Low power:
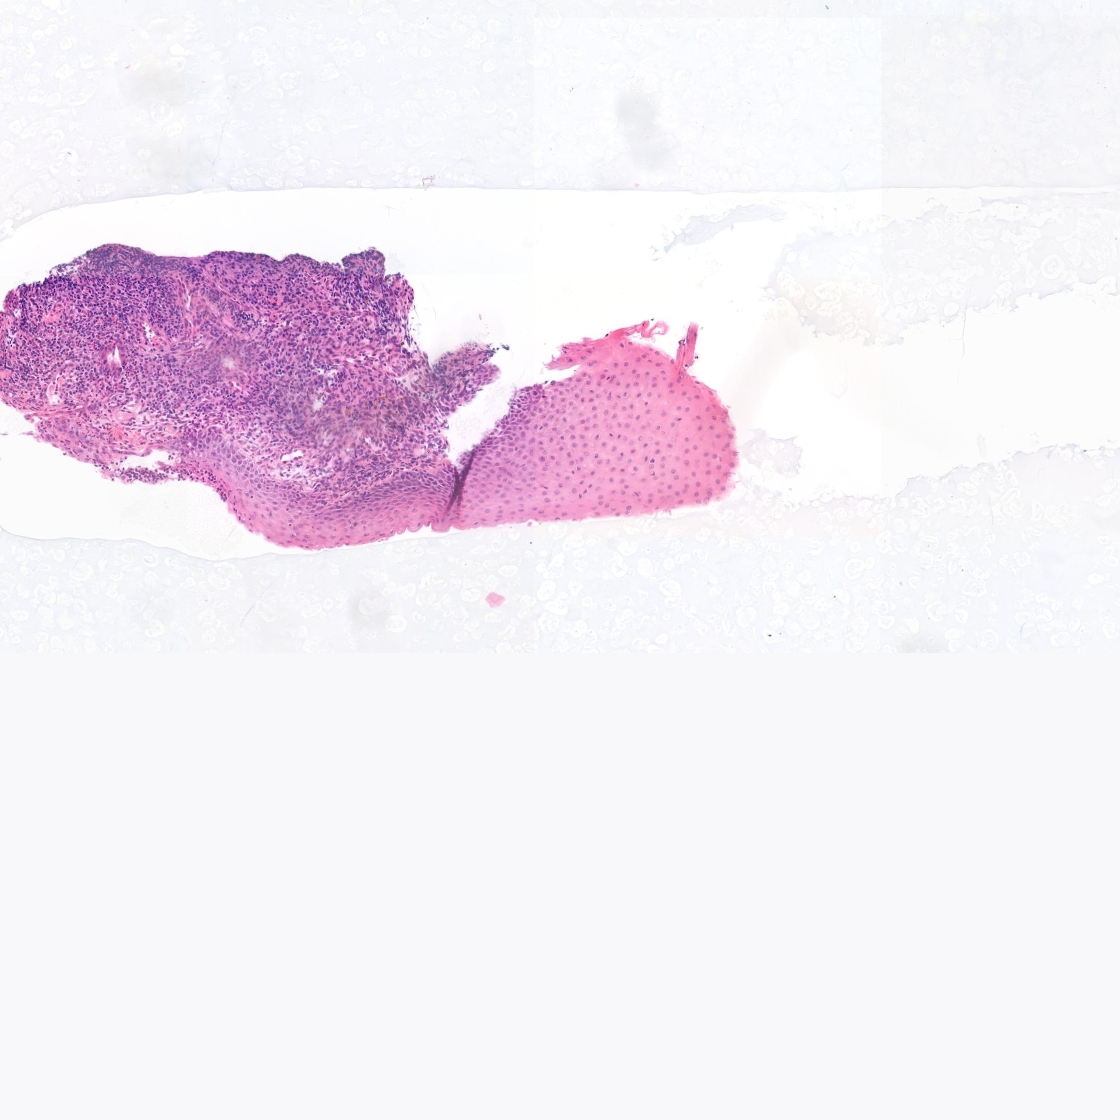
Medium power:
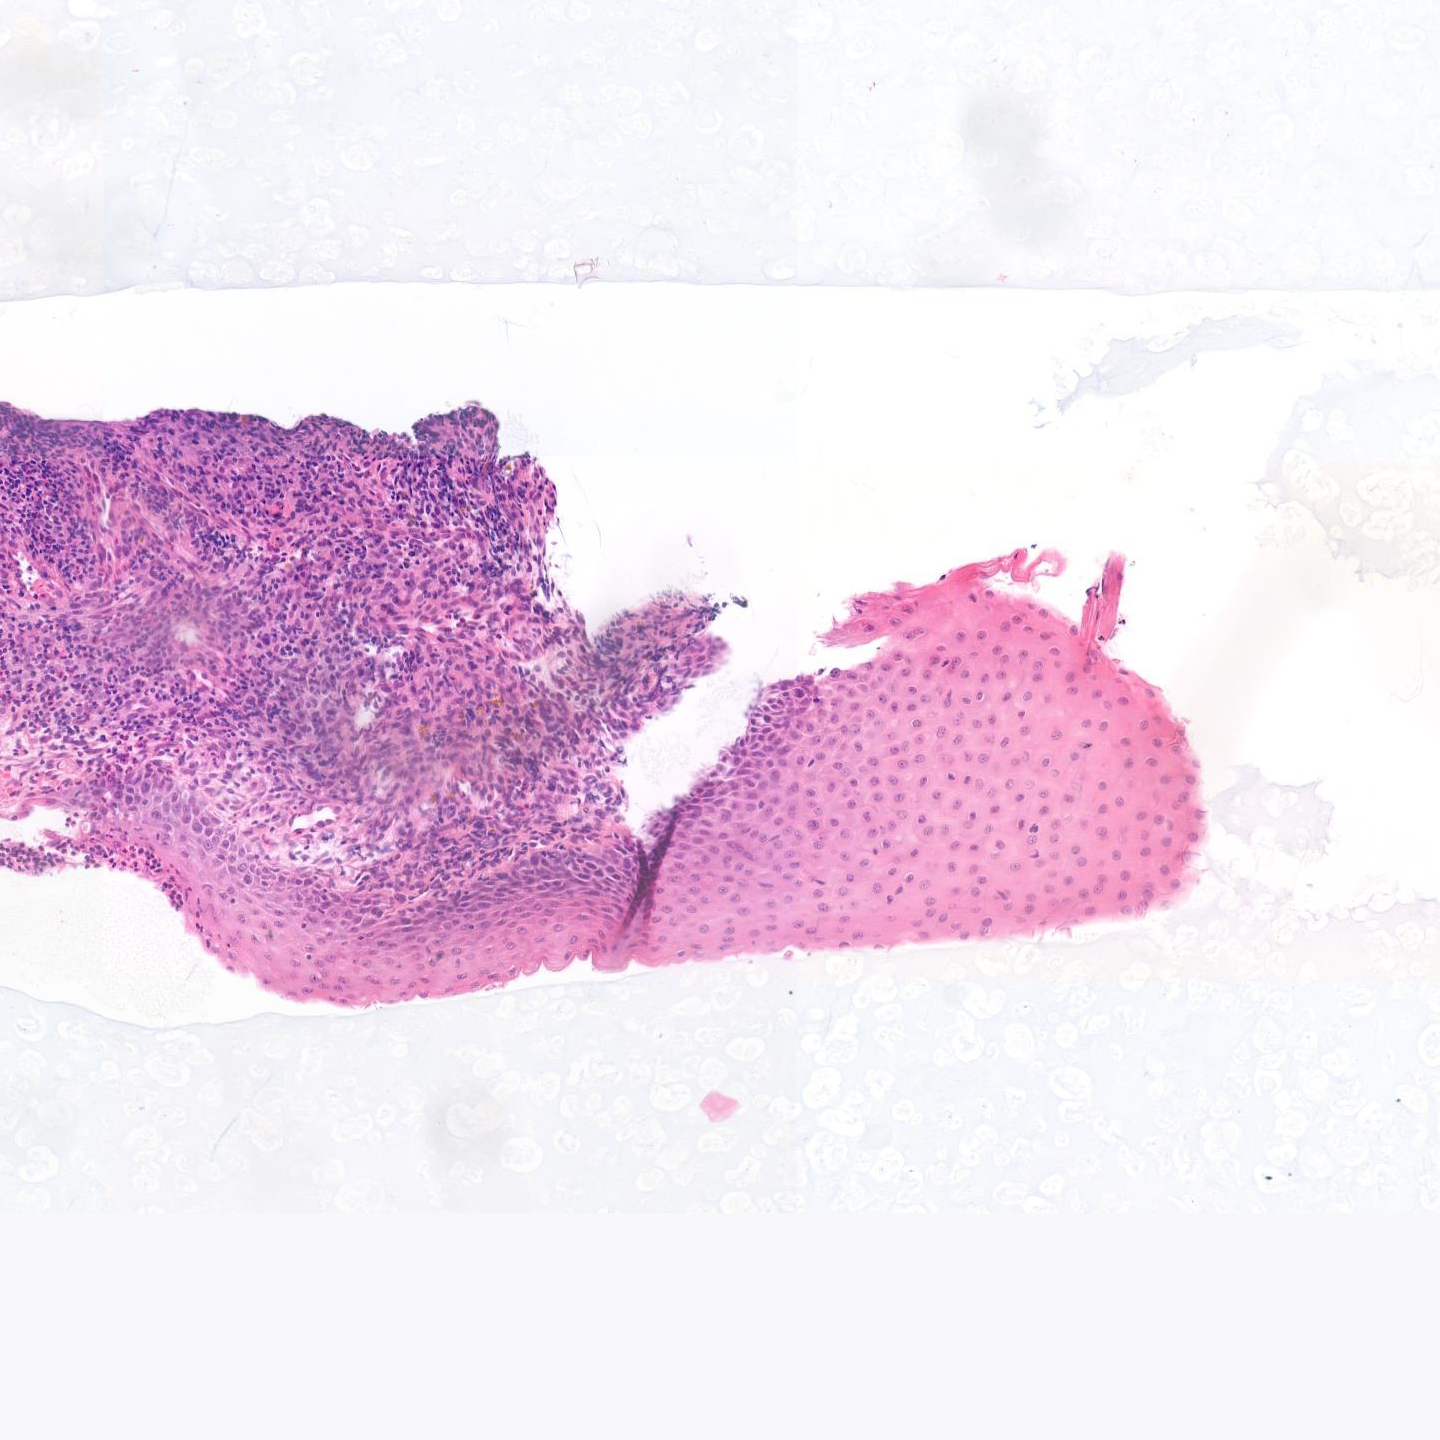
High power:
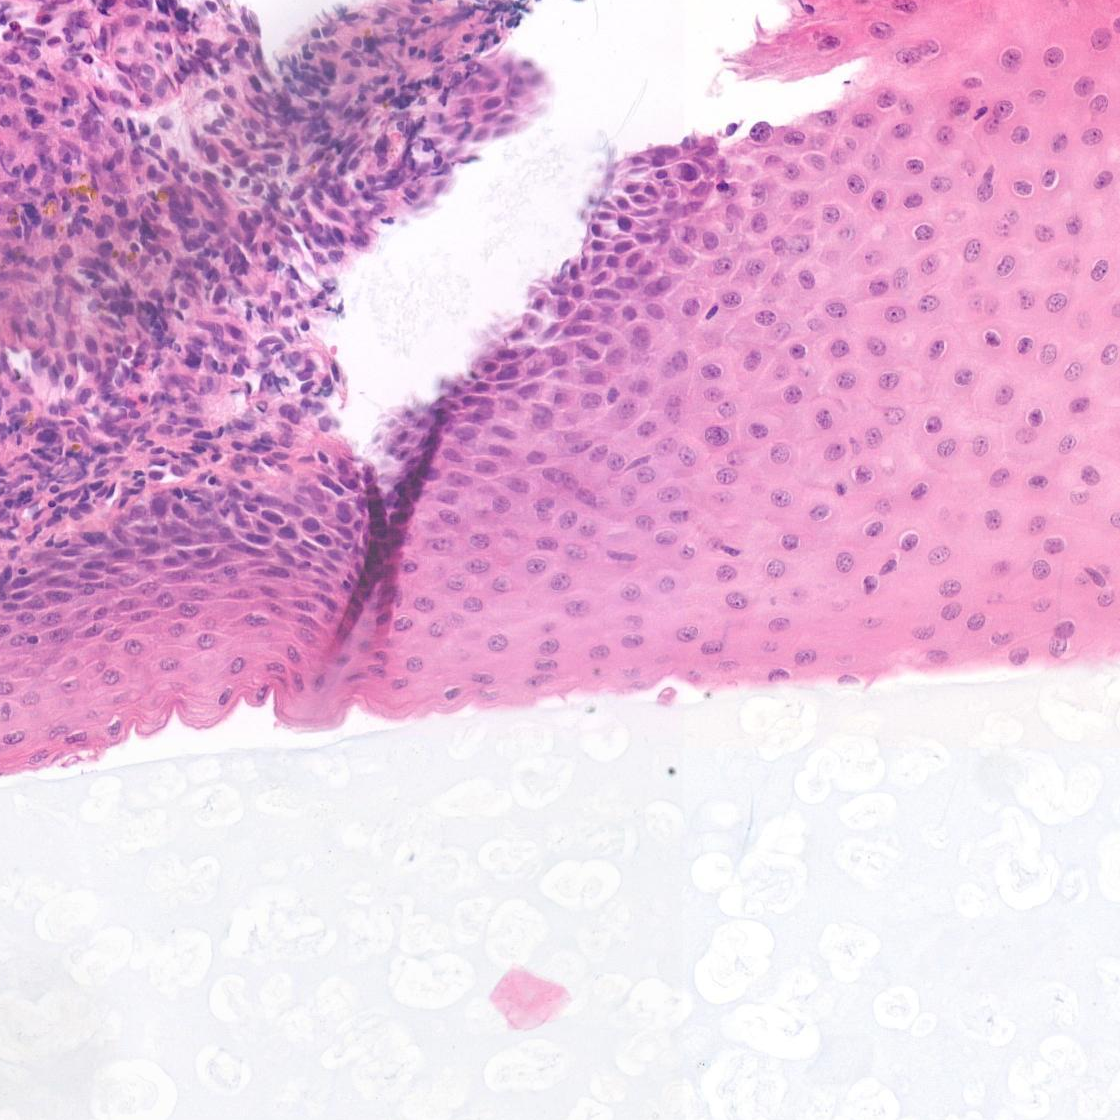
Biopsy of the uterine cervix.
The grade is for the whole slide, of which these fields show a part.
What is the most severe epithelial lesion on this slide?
Slide grade: benign.